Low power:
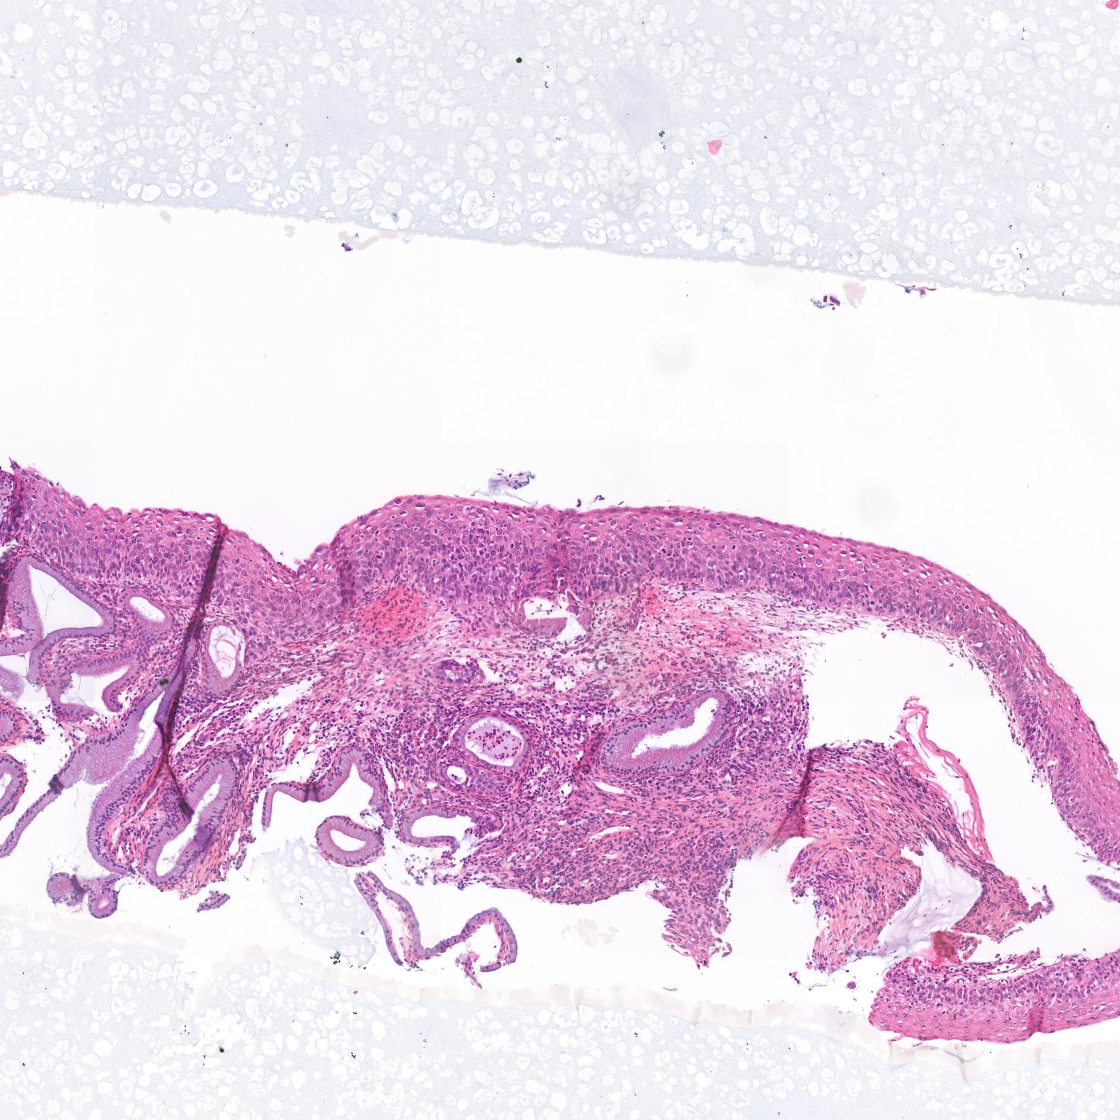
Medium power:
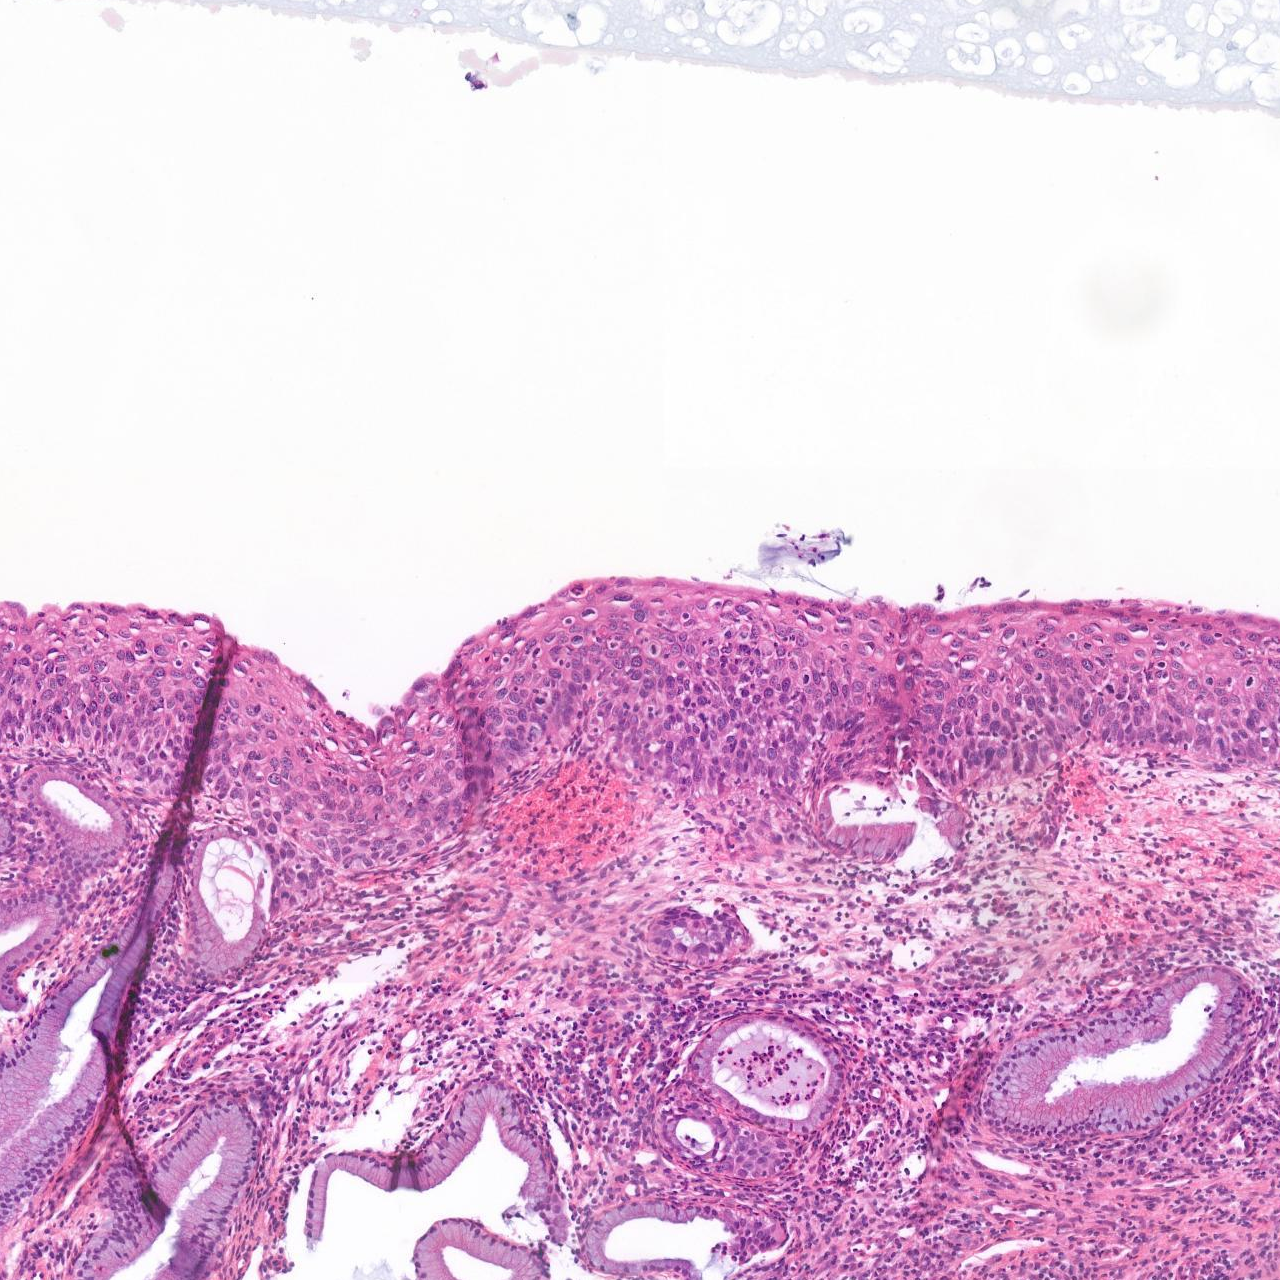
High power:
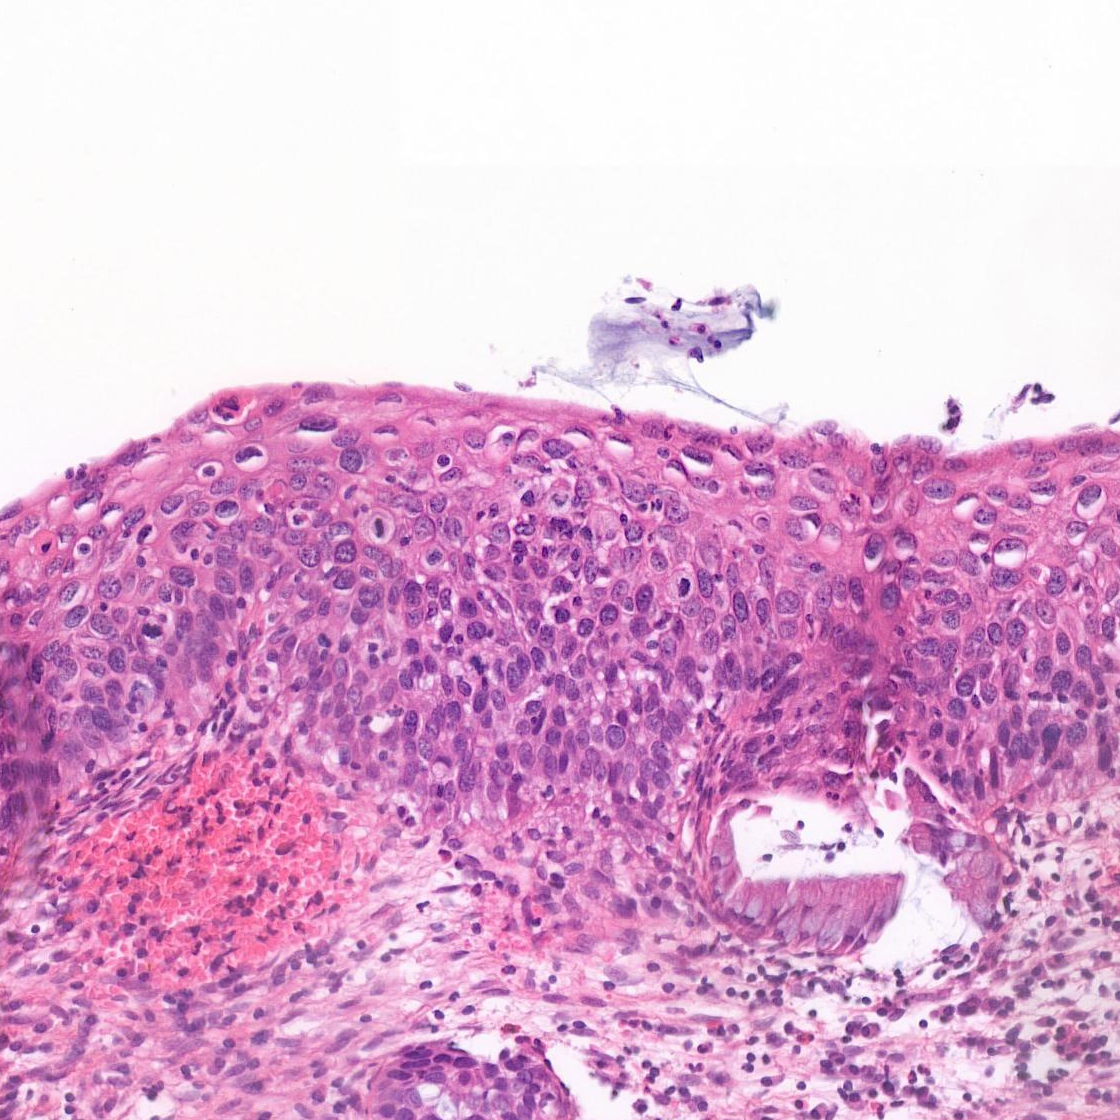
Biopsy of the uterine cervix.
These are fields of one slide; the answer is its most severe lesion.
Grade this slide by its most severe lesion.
Most severe finding on the slide: HSIL (high-grade squamous intraepithelial lesion).